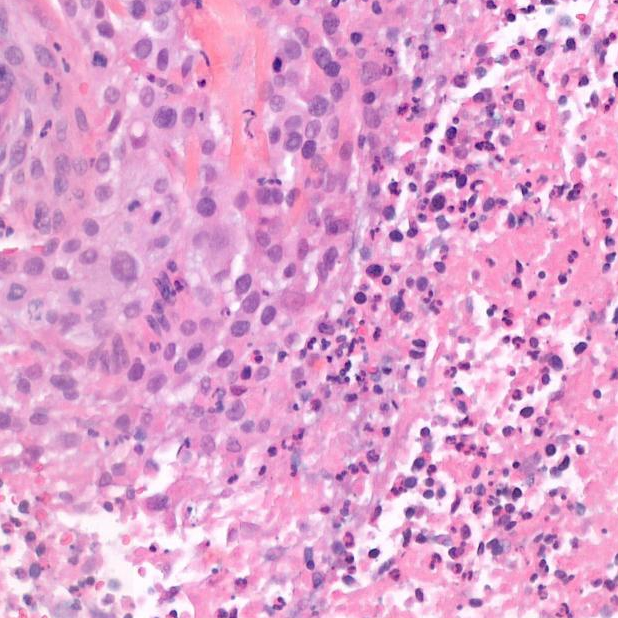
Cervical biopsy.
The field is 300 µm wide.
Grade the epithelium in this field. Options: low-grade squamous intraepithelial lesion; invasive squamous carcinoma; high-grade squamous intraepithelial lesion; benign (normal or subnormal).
Invasive squamous carcinoma.